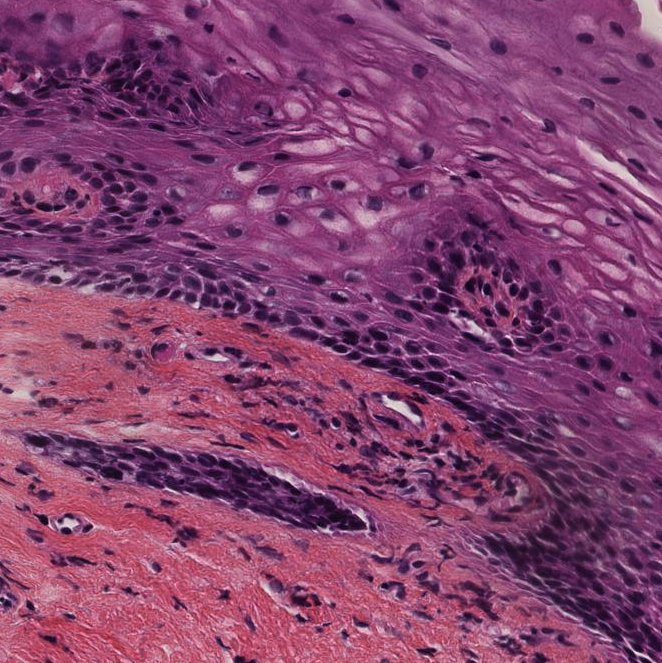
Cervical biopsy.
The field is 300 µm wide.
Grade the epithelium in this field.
Benign (normal or subnormal).